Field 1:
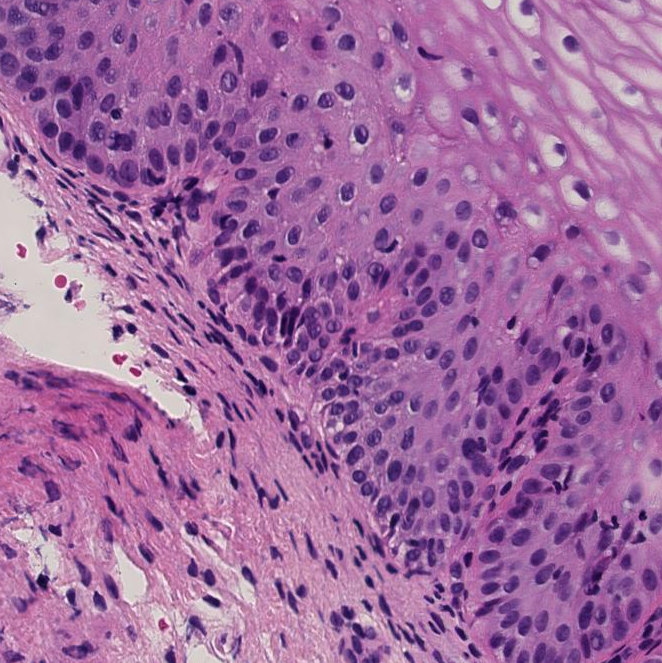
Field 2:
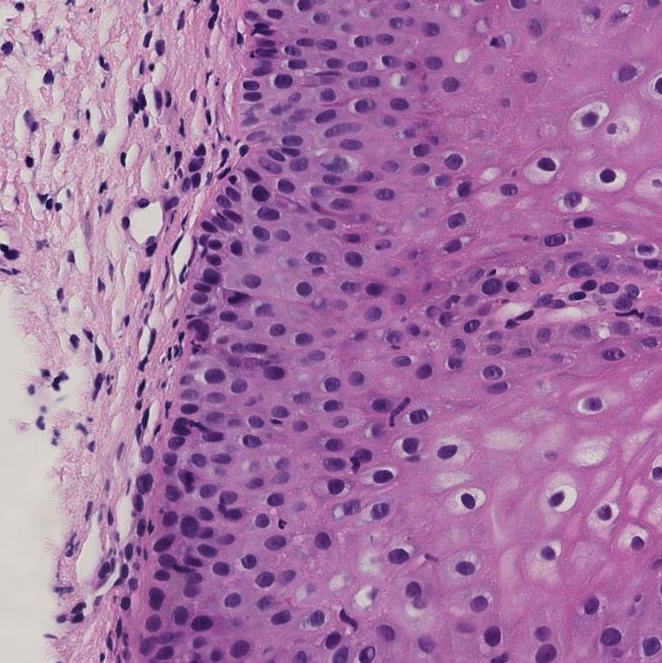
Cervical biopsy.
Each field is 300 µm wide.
Field 1: benign.
Field 2: benign.